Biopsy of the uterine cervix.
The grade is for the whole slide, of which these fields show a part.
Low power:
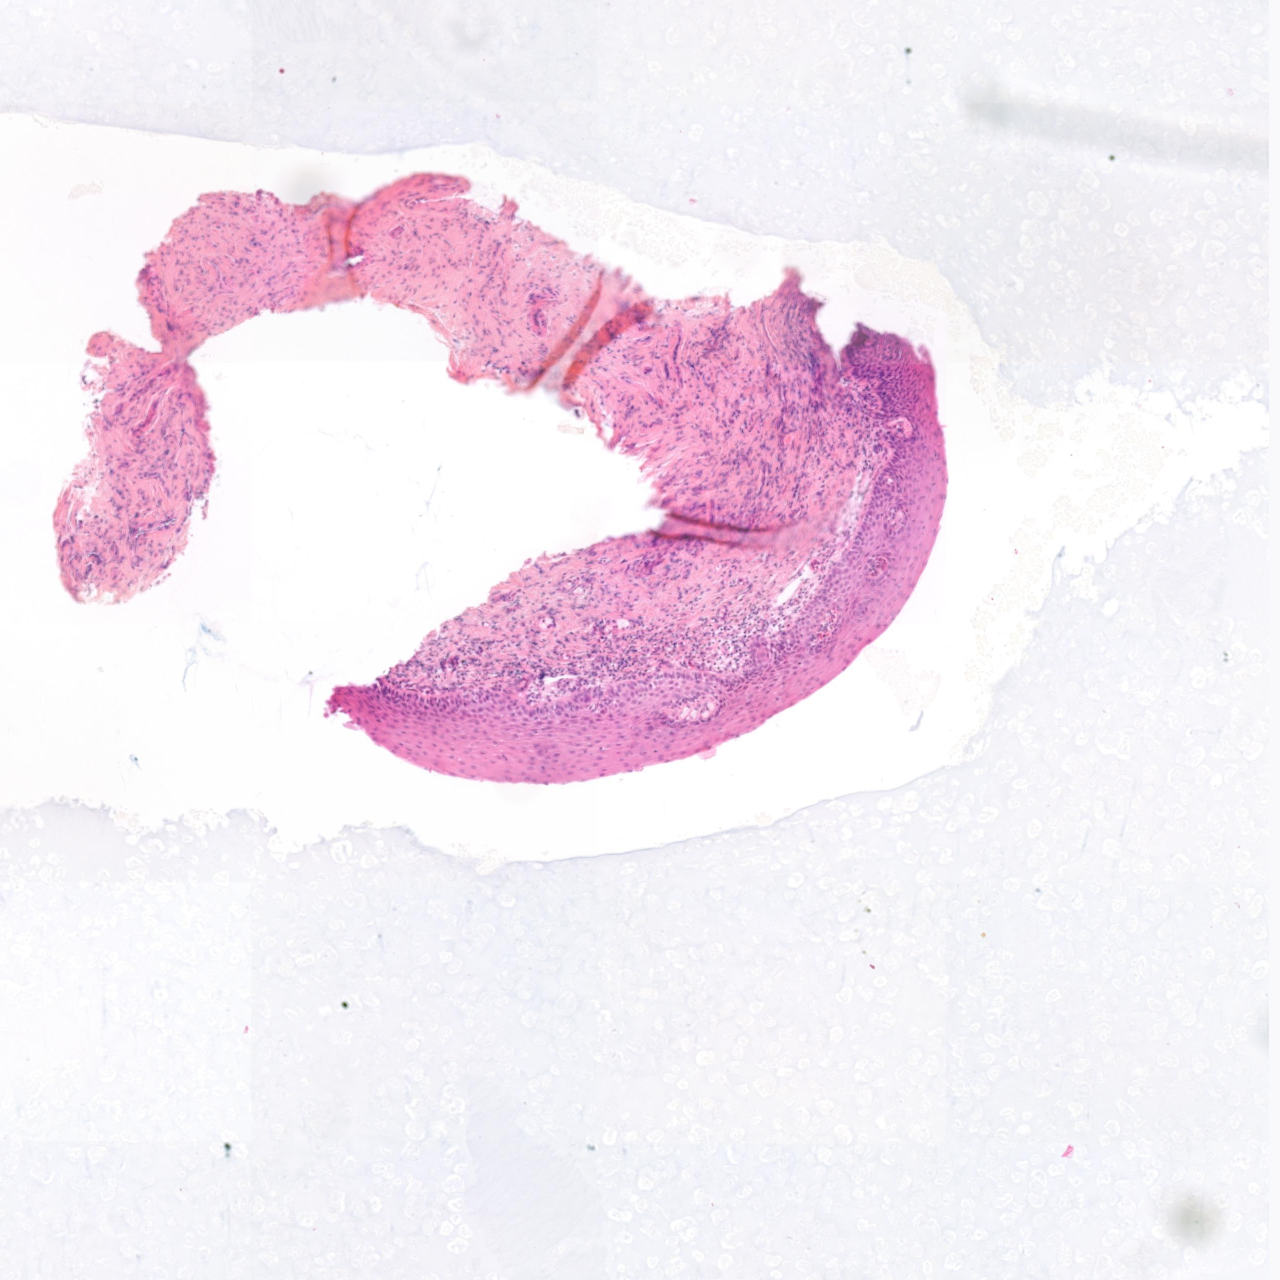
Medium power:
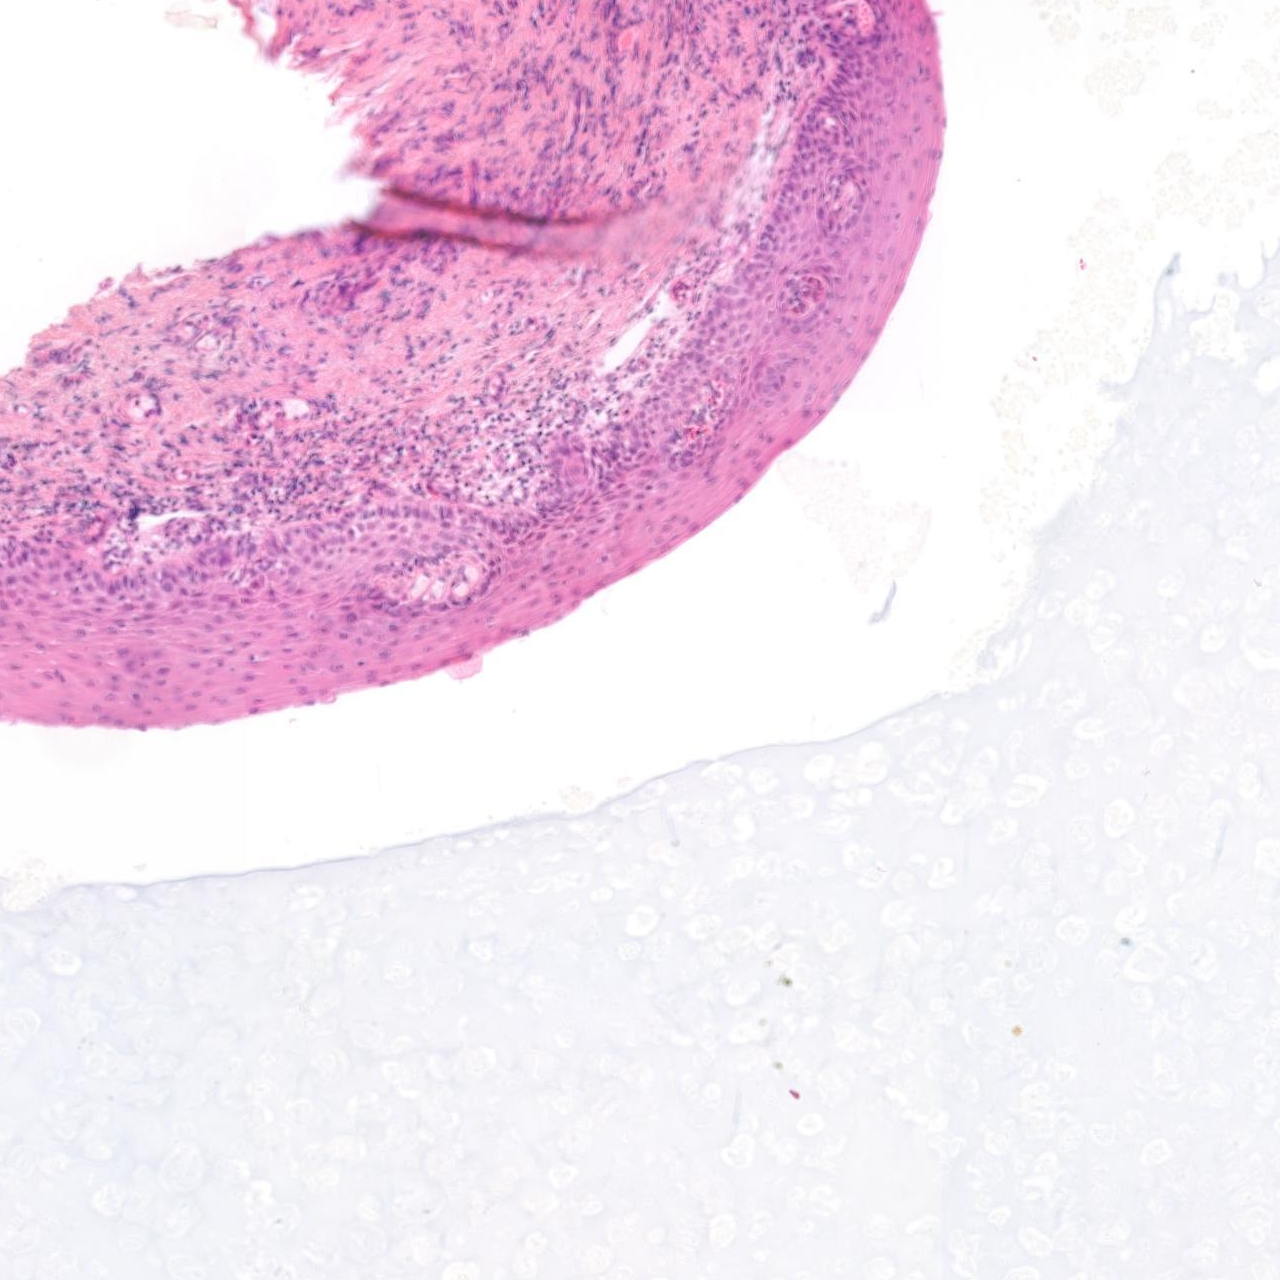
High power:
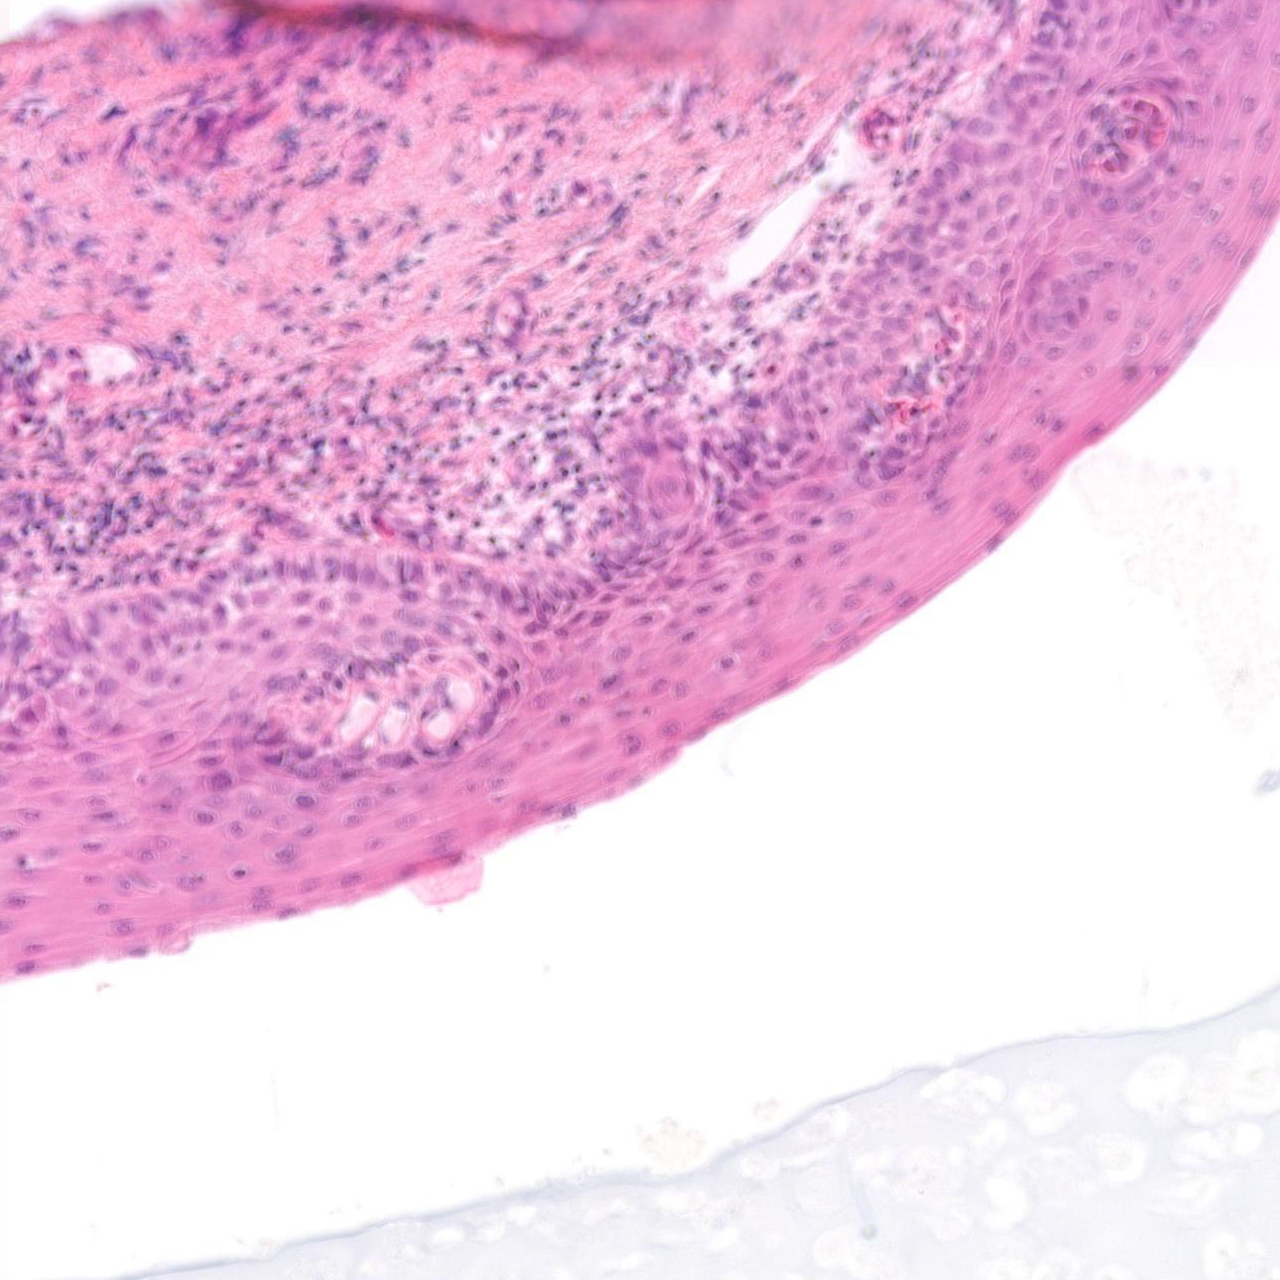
Slide grade: benign (normal or subnormal).